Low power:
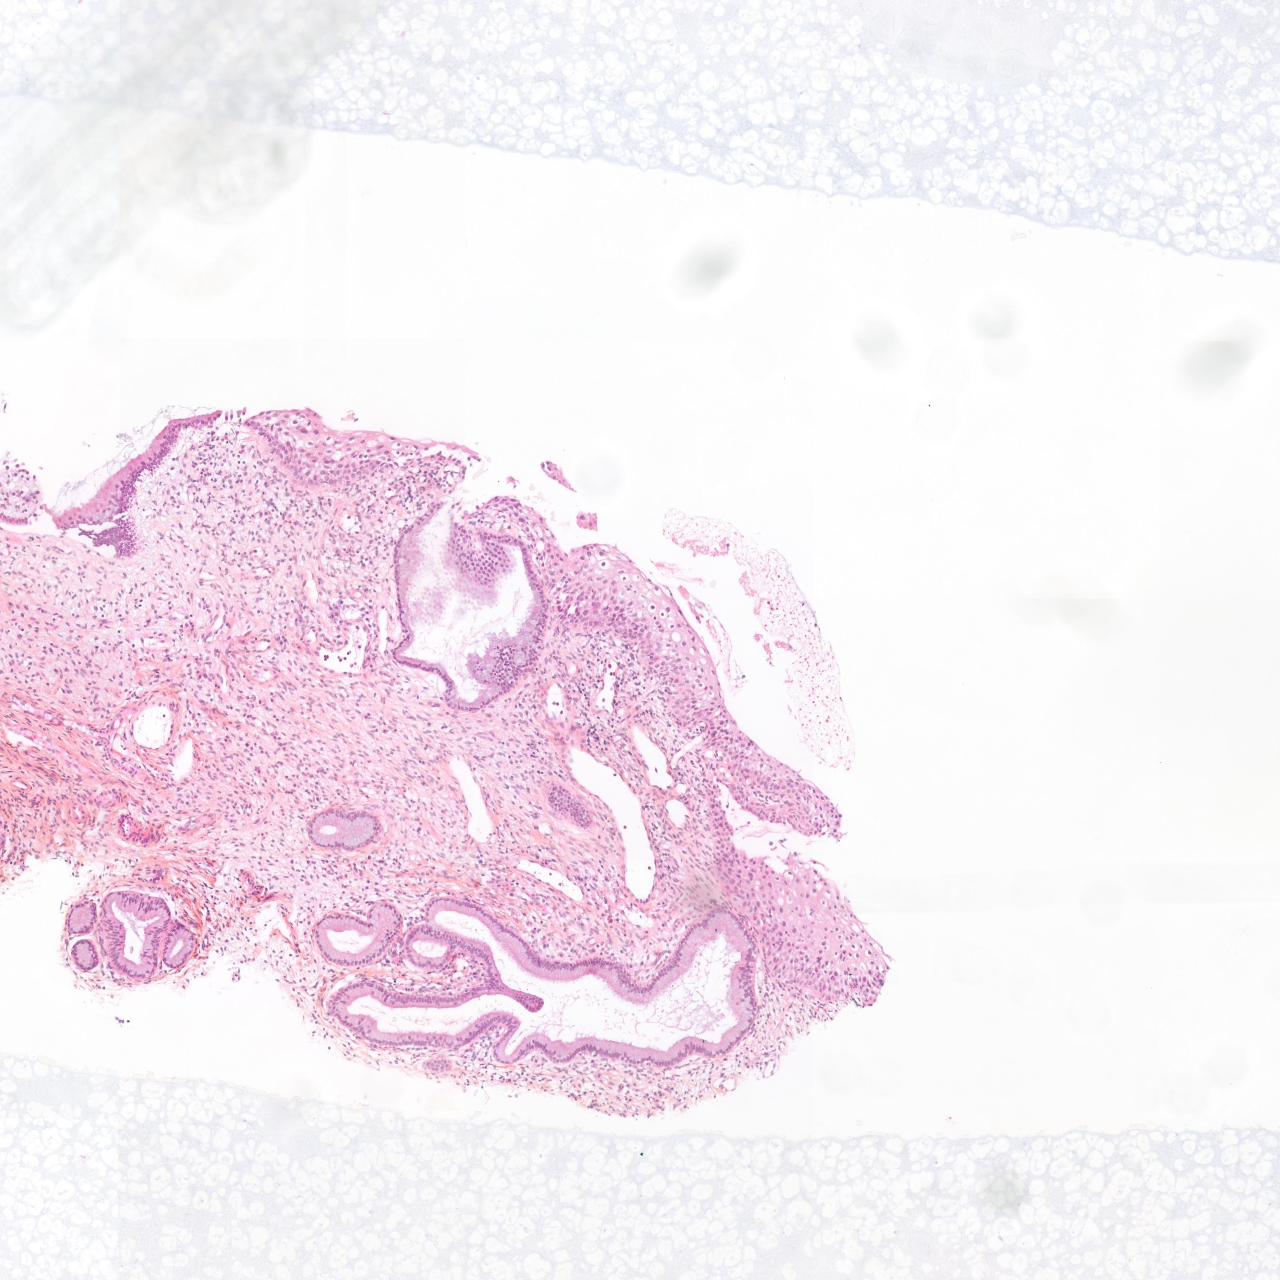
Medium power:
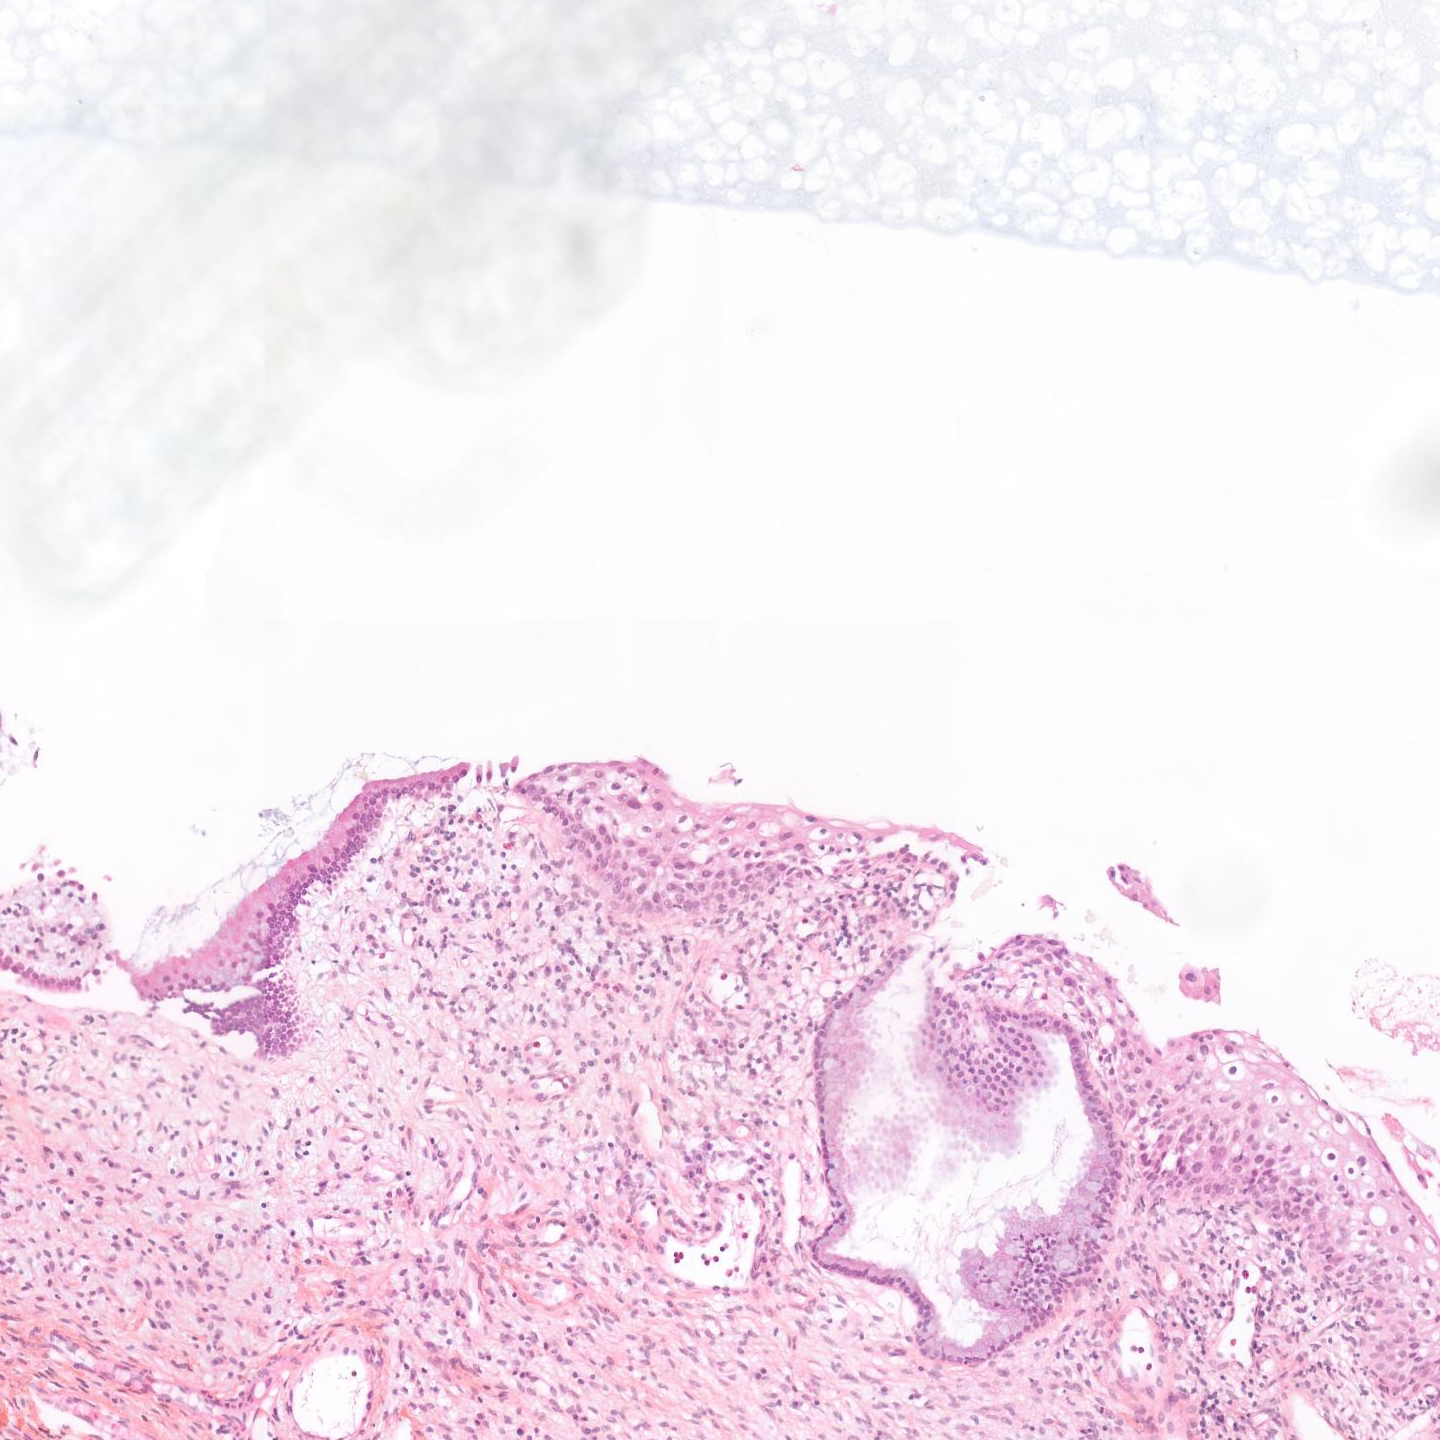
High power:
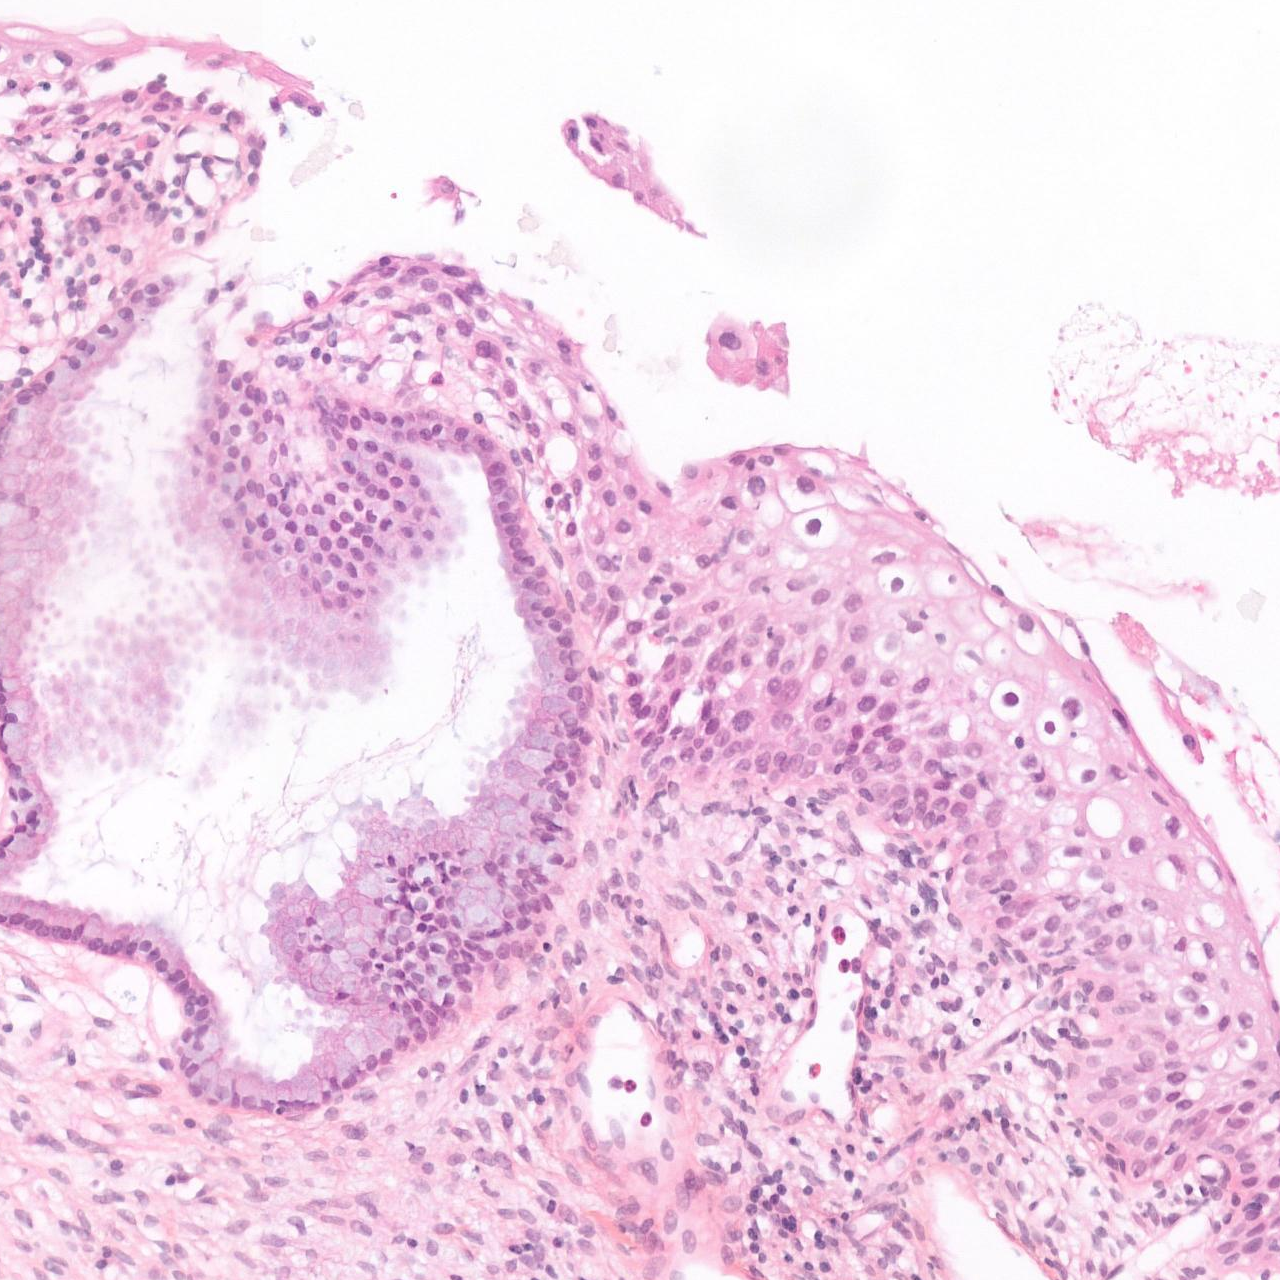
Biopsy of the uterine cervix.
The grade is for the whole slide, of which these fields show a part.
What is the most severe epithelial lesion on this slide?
Most severe finding on the slide: benign.